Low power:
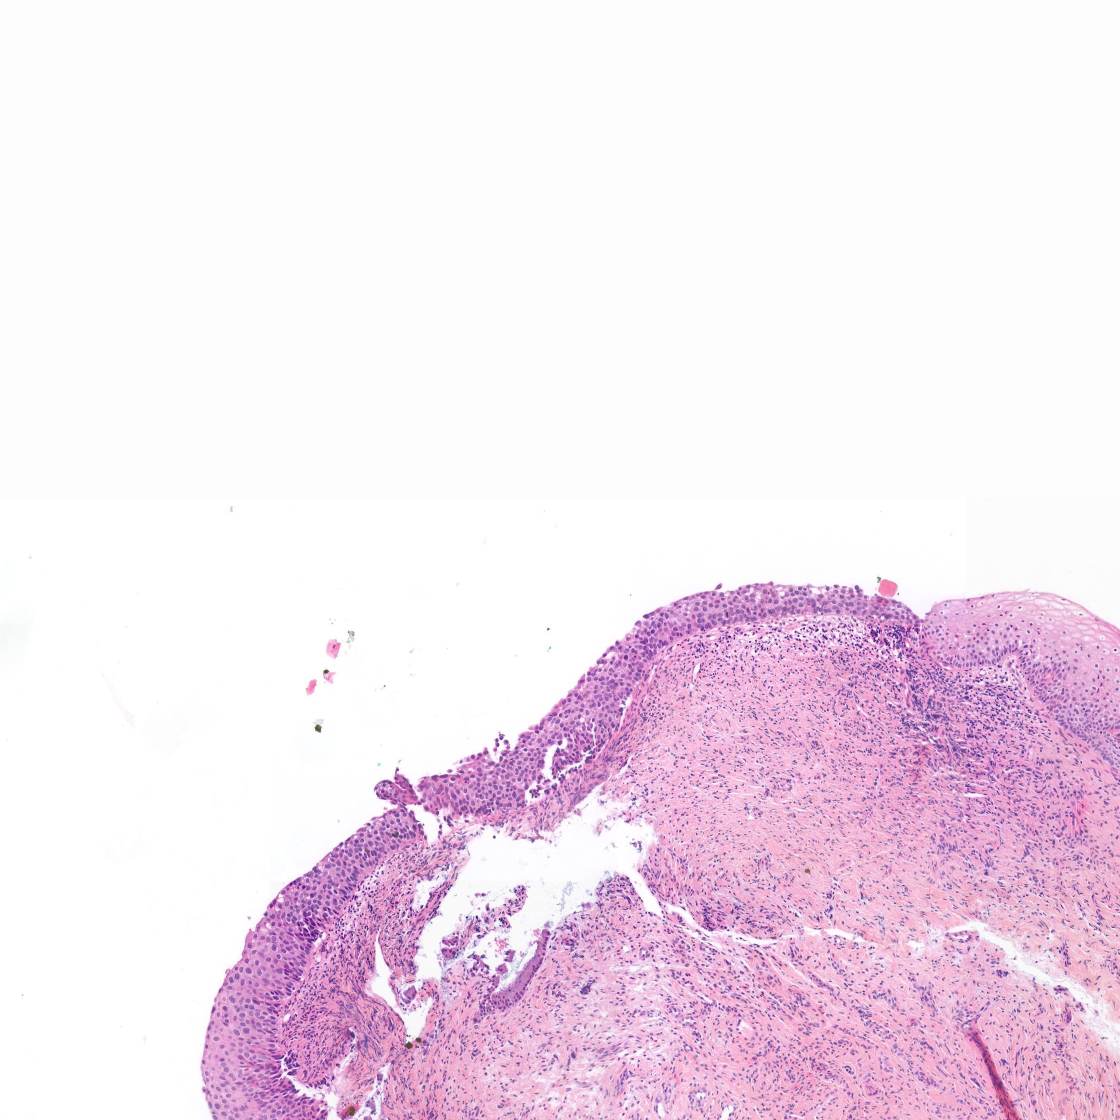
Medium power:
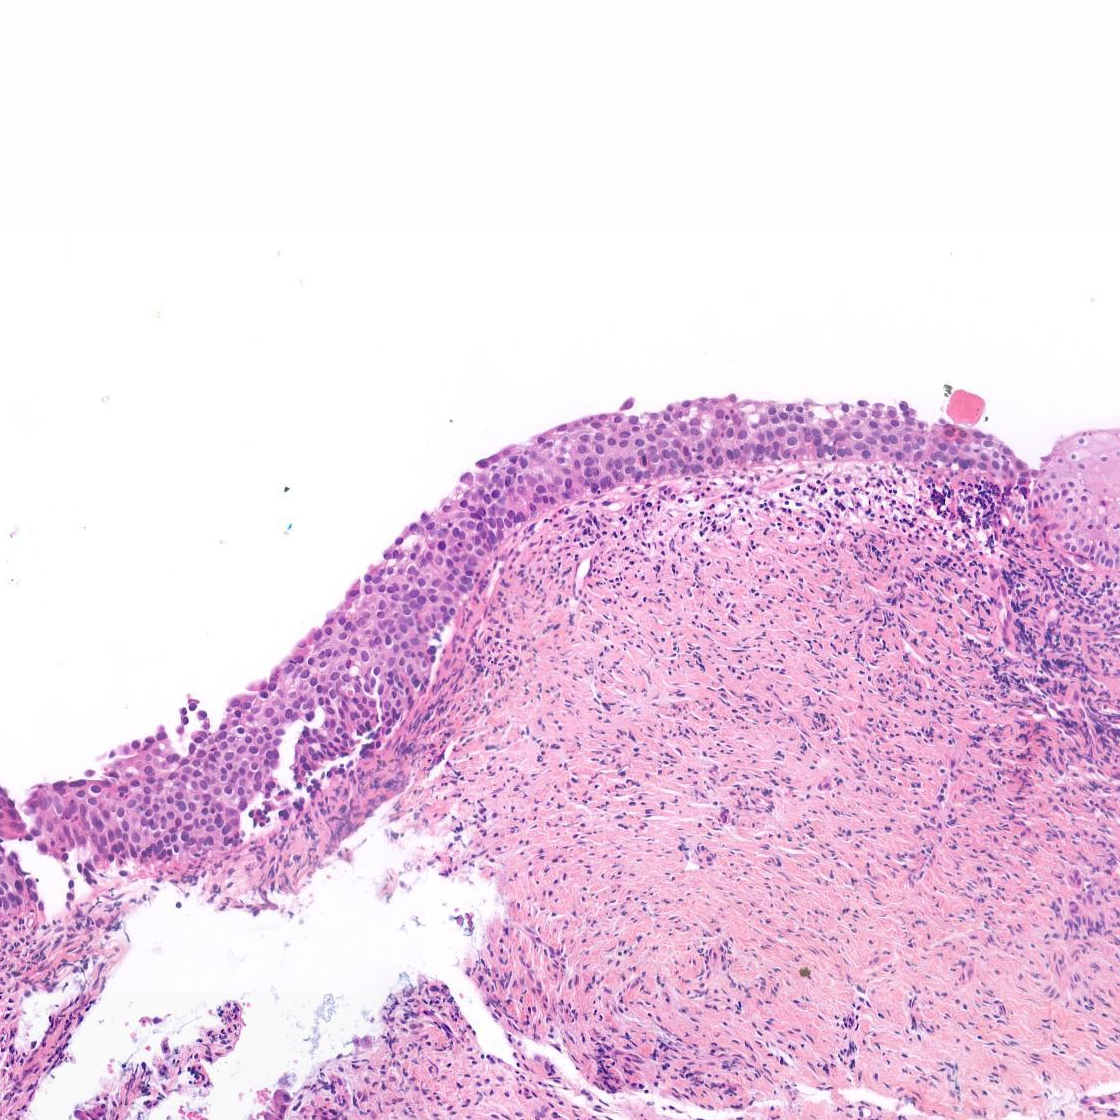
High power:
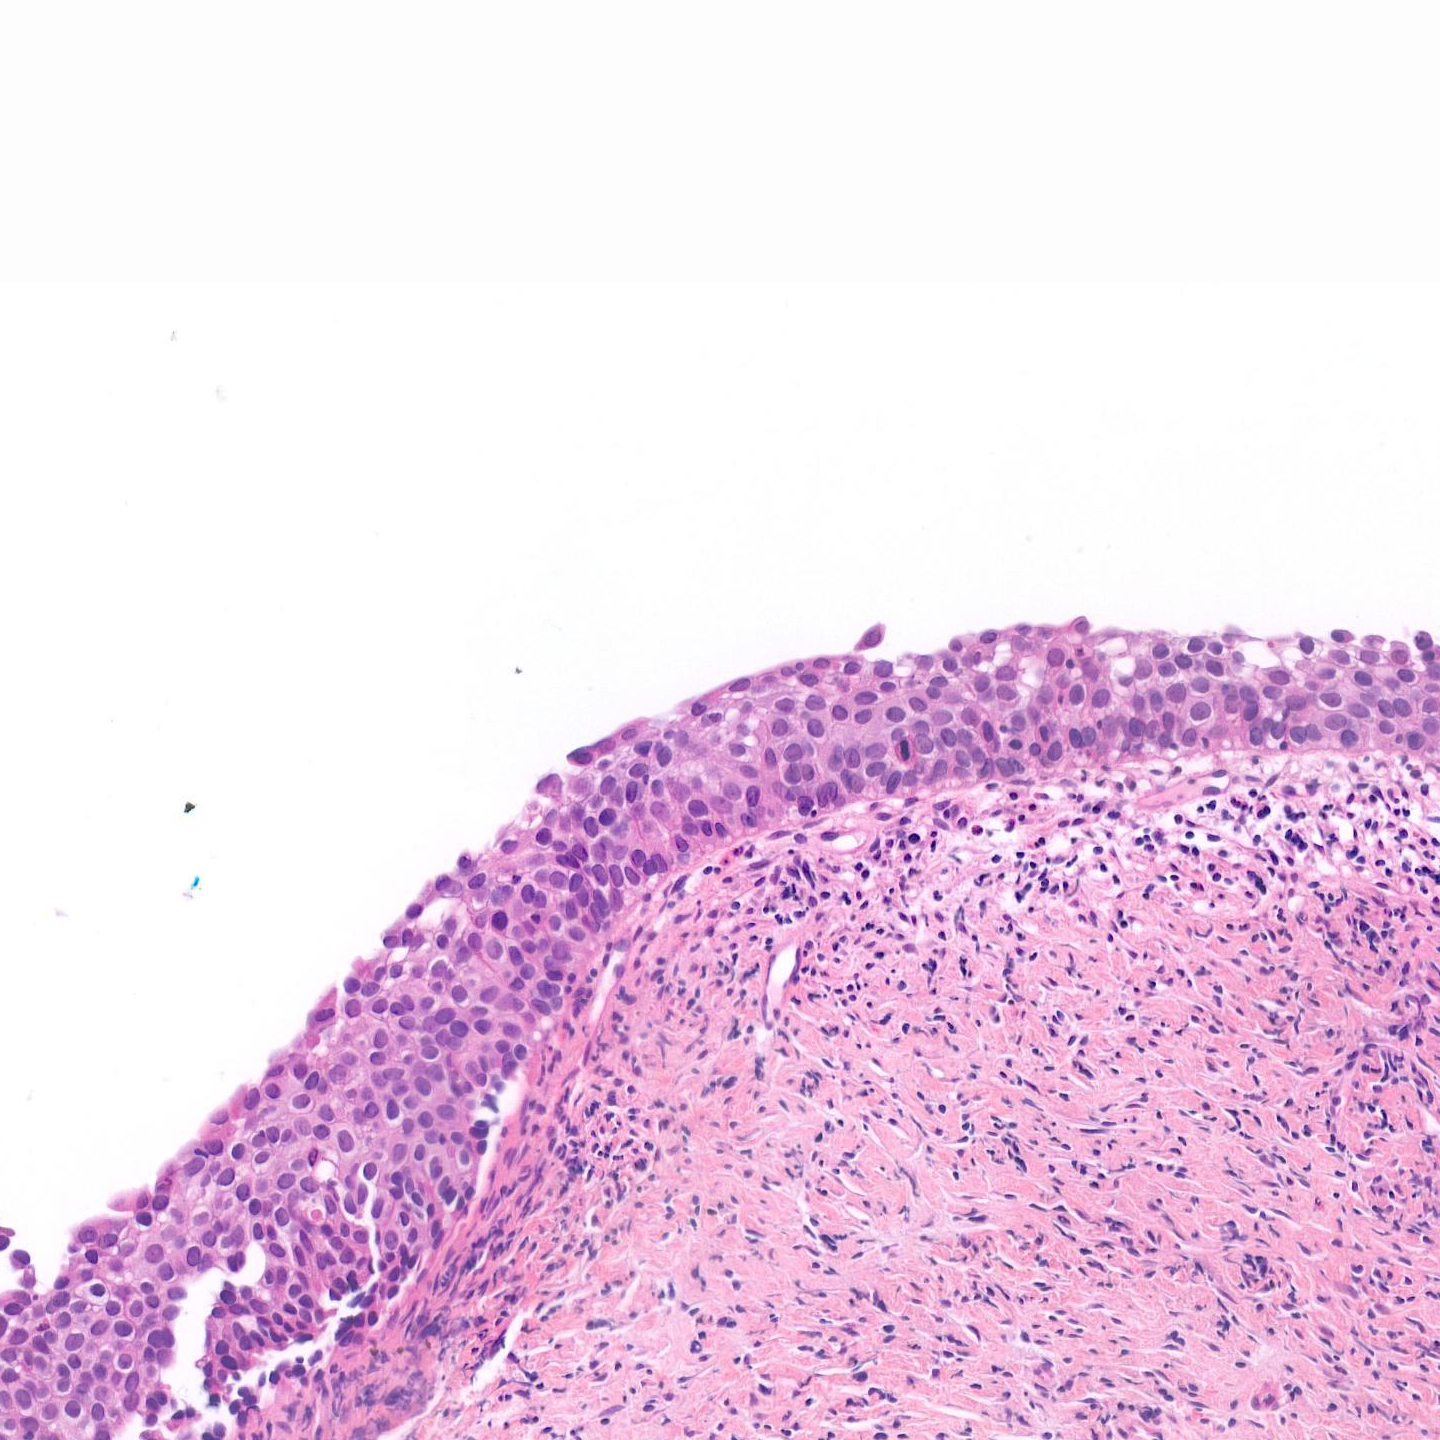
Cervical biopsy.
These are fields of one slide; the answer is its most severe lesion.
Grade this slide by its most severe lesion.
Most severe finding on the slide: HSIL (high-grade squamous intraepithelial lesion).